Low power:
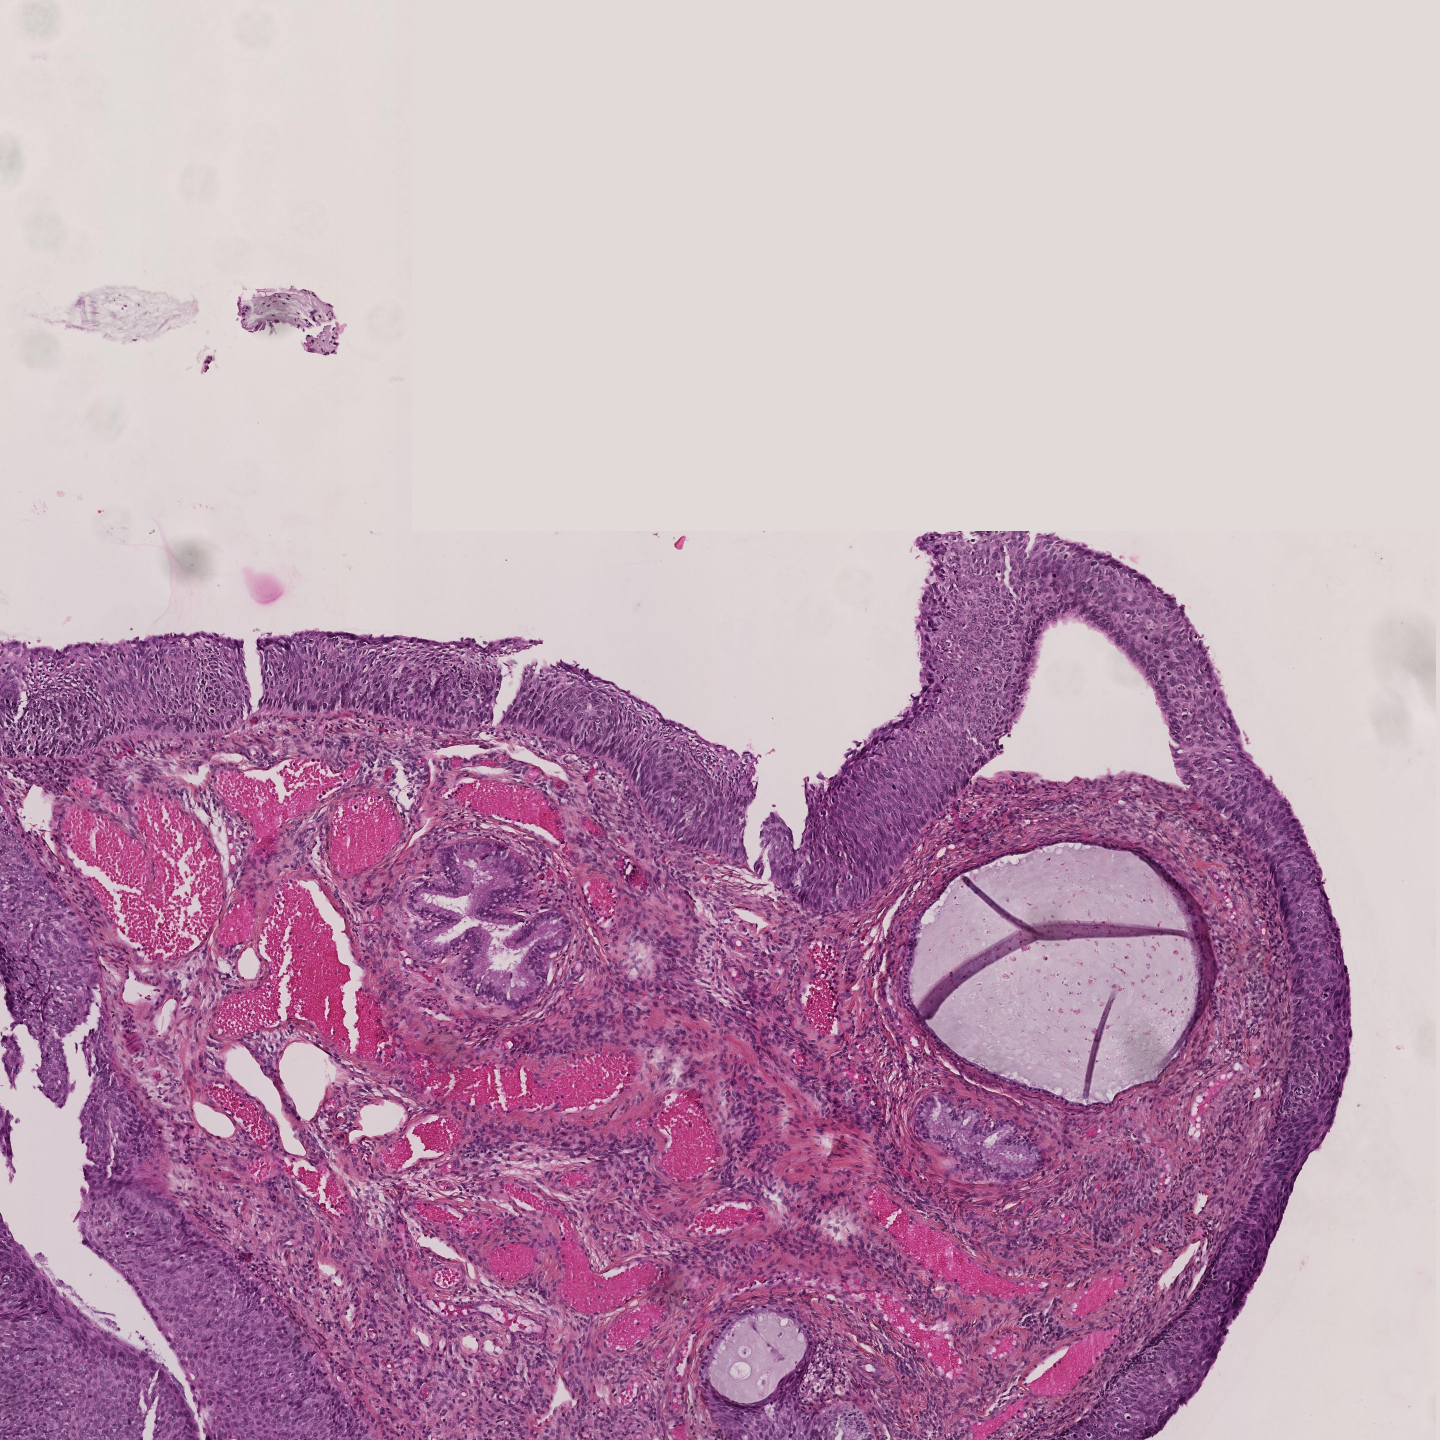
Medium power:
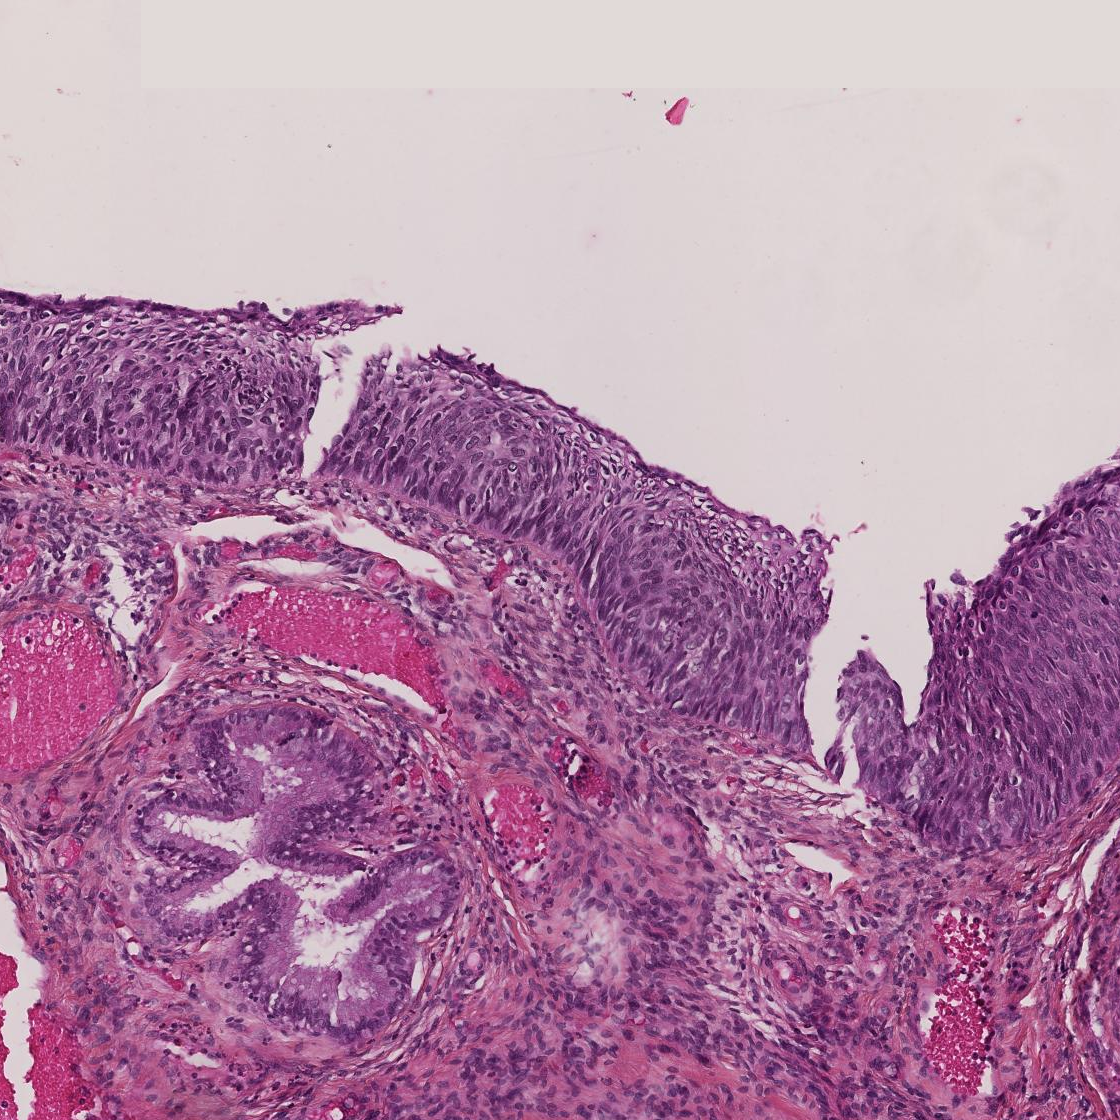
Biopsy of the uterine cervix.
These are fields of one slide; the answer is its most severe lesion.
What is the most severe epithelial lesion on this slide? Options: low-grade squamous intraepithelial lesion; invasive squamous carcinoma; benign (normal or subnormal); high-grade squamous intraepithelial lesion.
High-grade squamous intraepithelial lesion.